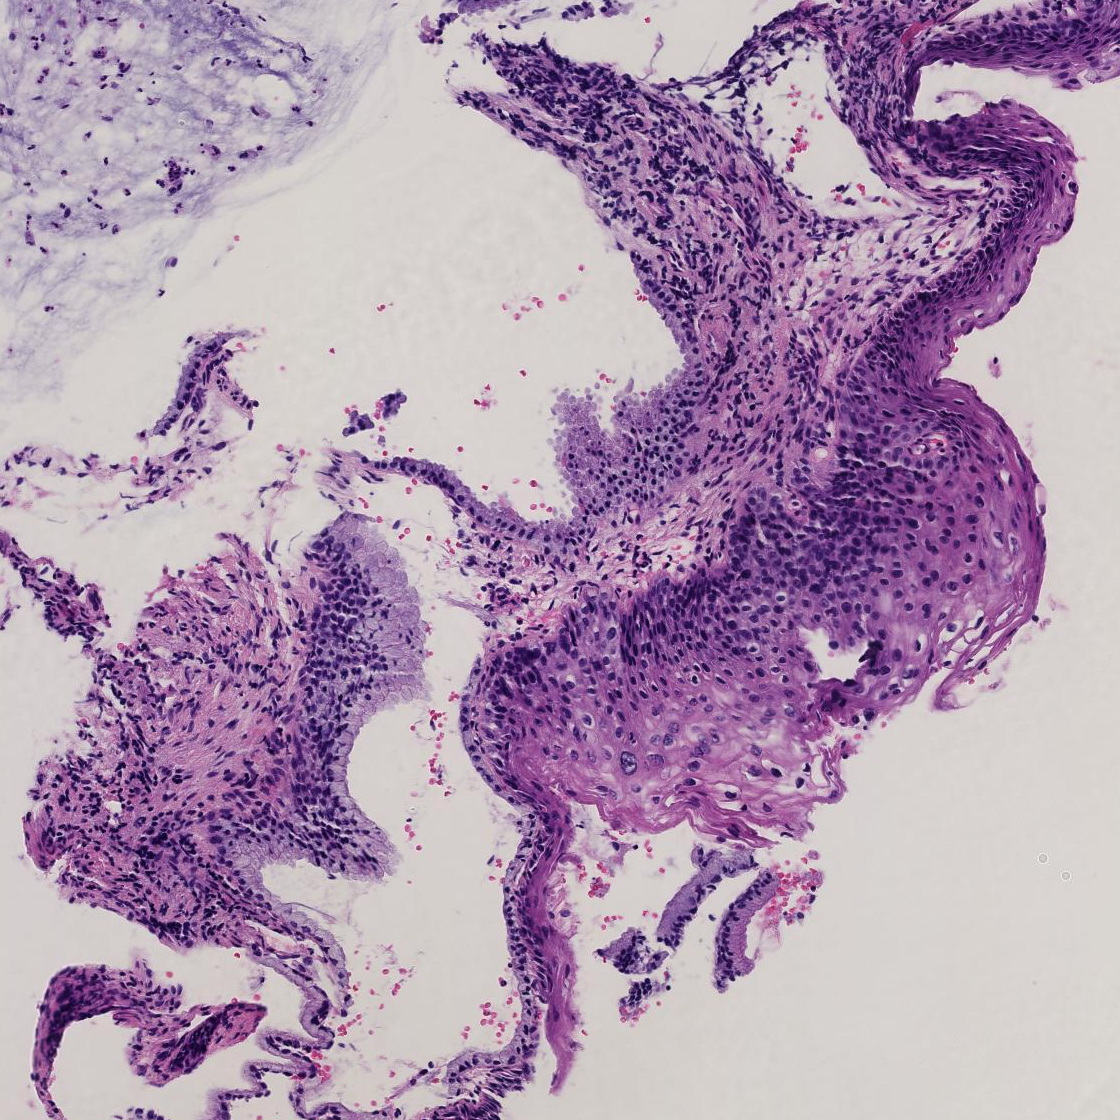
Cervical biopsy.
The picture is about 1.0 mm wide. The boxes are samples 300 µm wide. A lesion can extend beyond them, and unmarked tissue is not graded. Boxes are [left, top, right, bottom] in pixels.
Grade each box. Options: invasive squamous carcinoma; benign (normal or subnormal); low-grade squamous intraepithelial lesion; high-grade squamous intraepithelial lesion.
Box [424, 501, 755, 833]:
Low-grade squamous intraepithelial lesion.
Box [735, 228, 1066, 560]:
Low-grade squamous intraepithelial lesion.